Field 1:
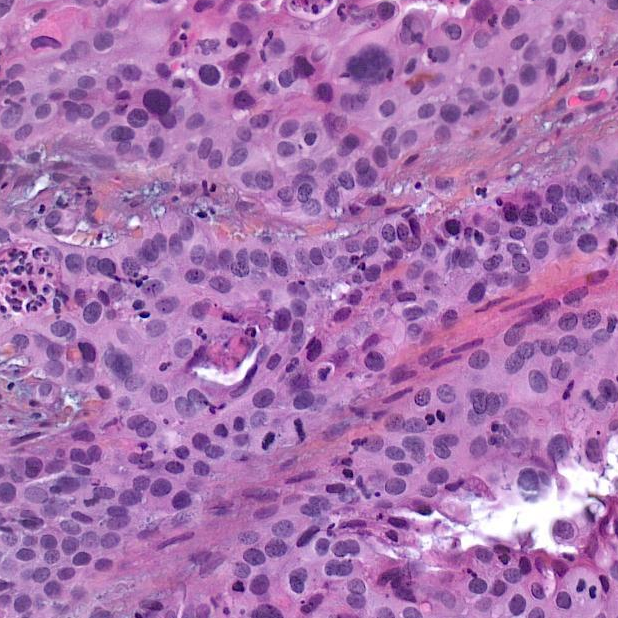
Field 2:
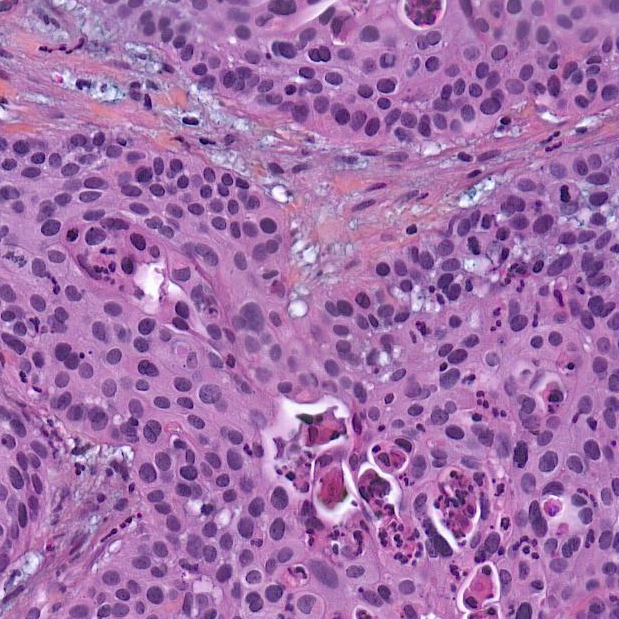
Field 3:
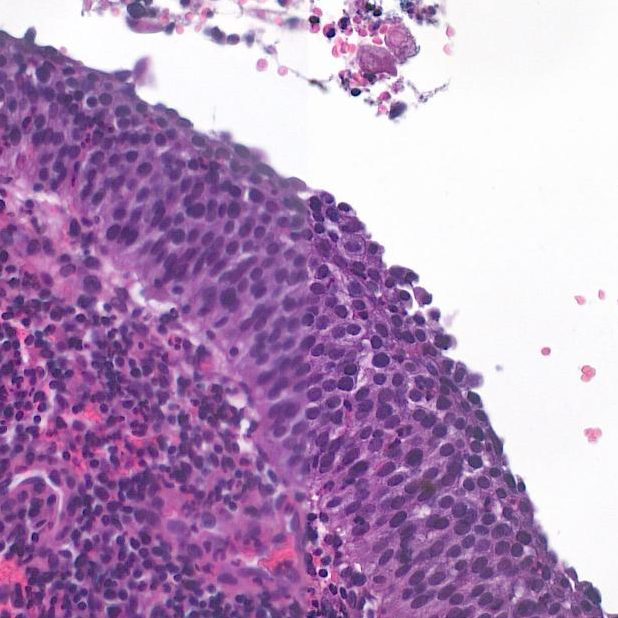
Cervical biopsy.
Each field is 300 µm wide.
Field 1: invasive squamous carcinoma.
Field 2: invasive squamous carcinoma.
Field 3: HSIL (high-grade squamous intraepithelial lesion).